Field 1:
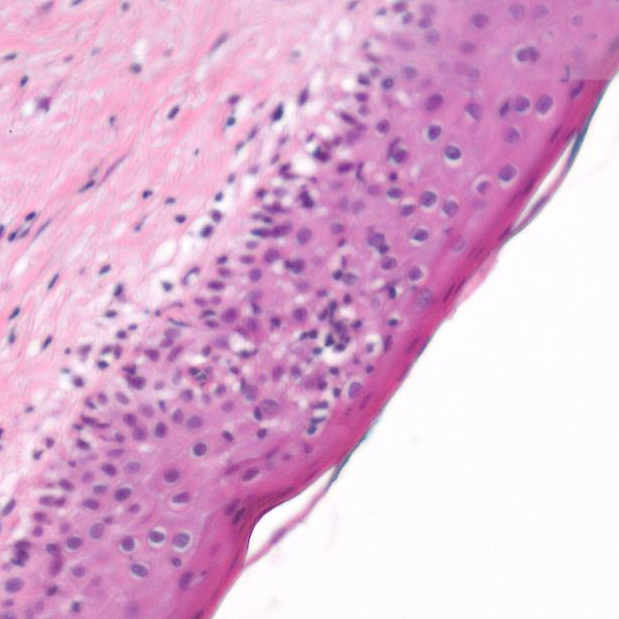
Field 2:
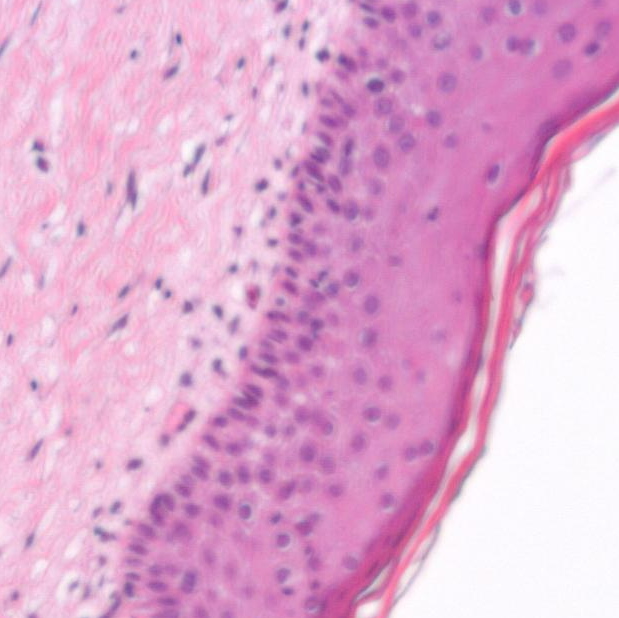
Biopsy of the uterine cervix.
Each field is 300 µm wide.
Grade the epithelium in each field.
Field 1: benign.
Field 2: benign.